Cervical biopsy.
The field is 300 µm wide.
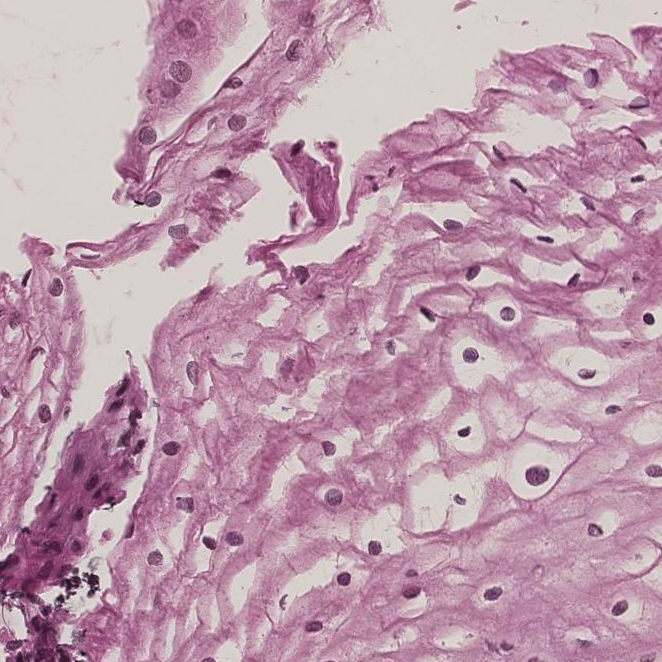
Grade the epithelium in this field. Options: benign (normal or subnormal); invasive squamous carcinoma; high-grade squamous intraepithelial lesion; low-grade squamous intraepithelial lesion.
Benign (normal or subnormal).